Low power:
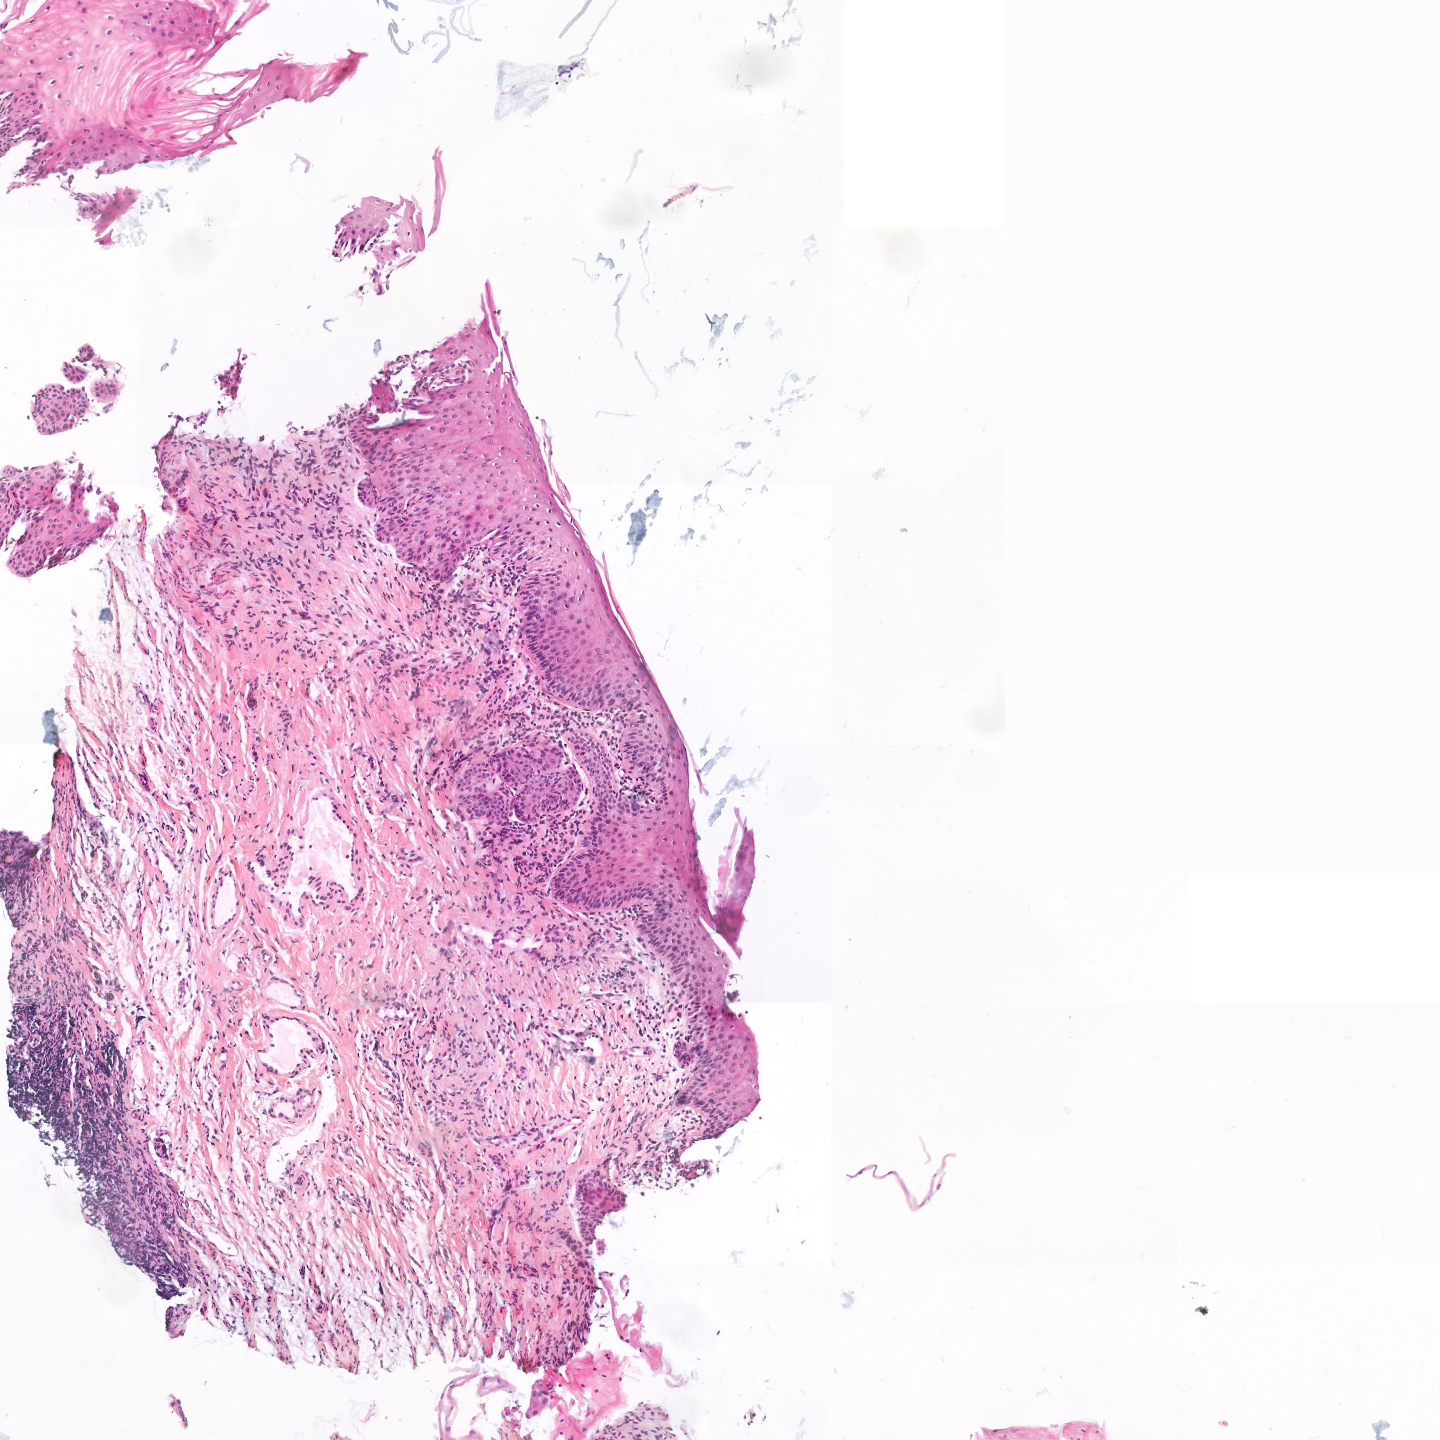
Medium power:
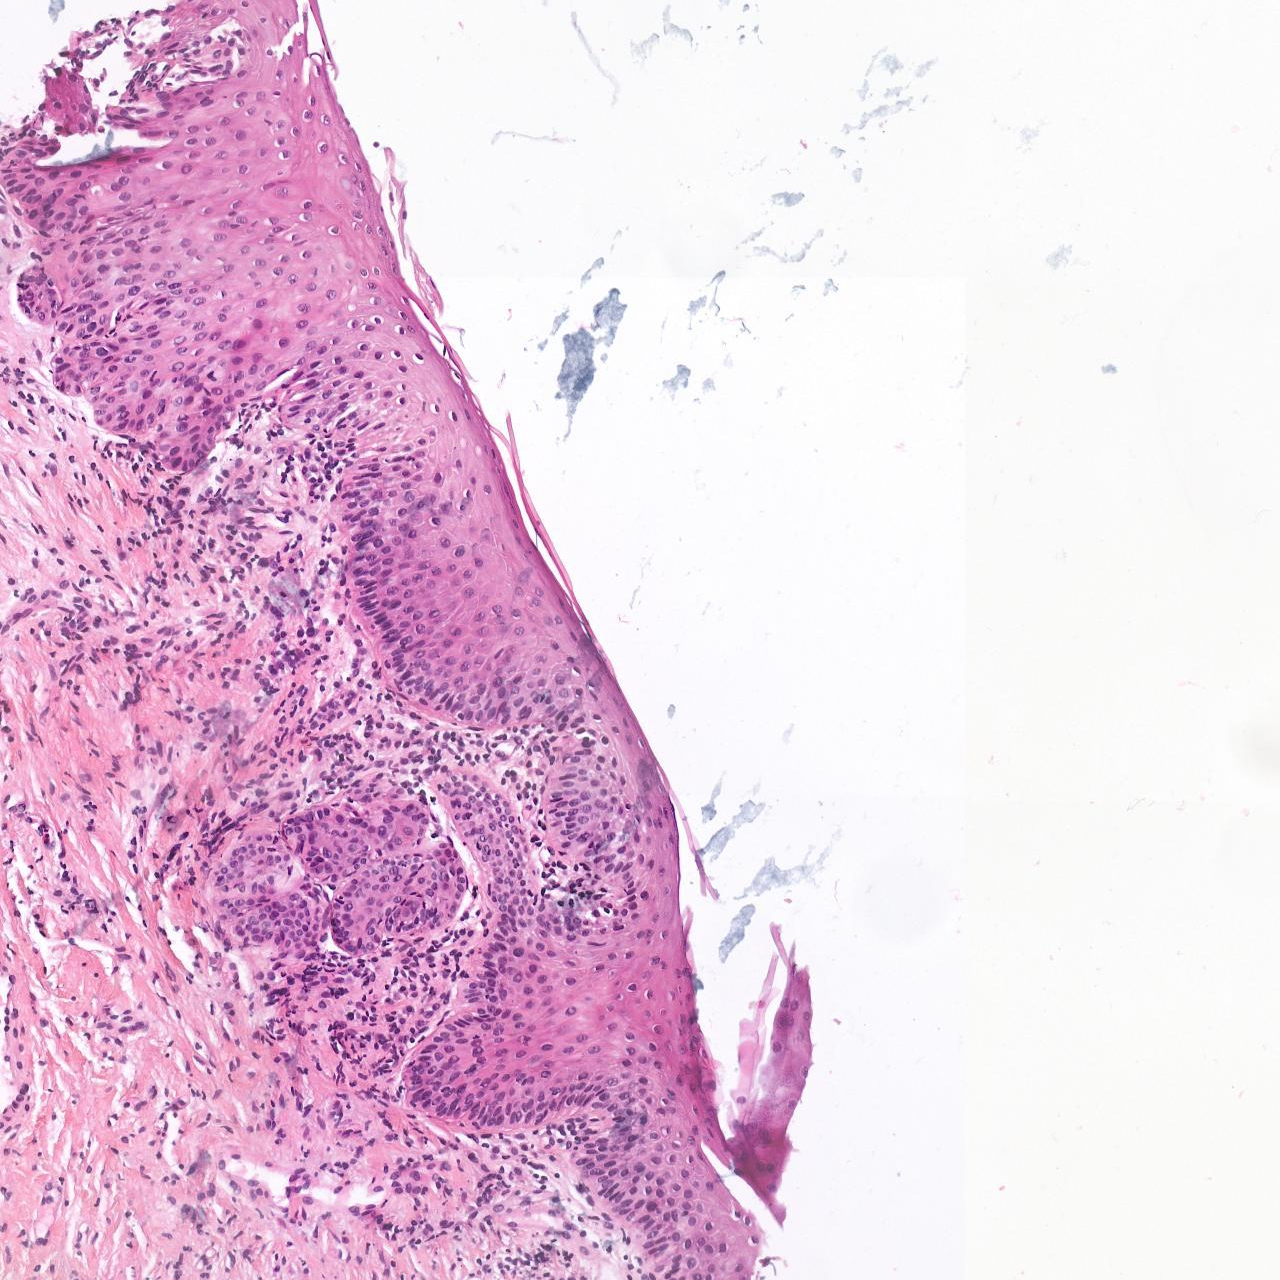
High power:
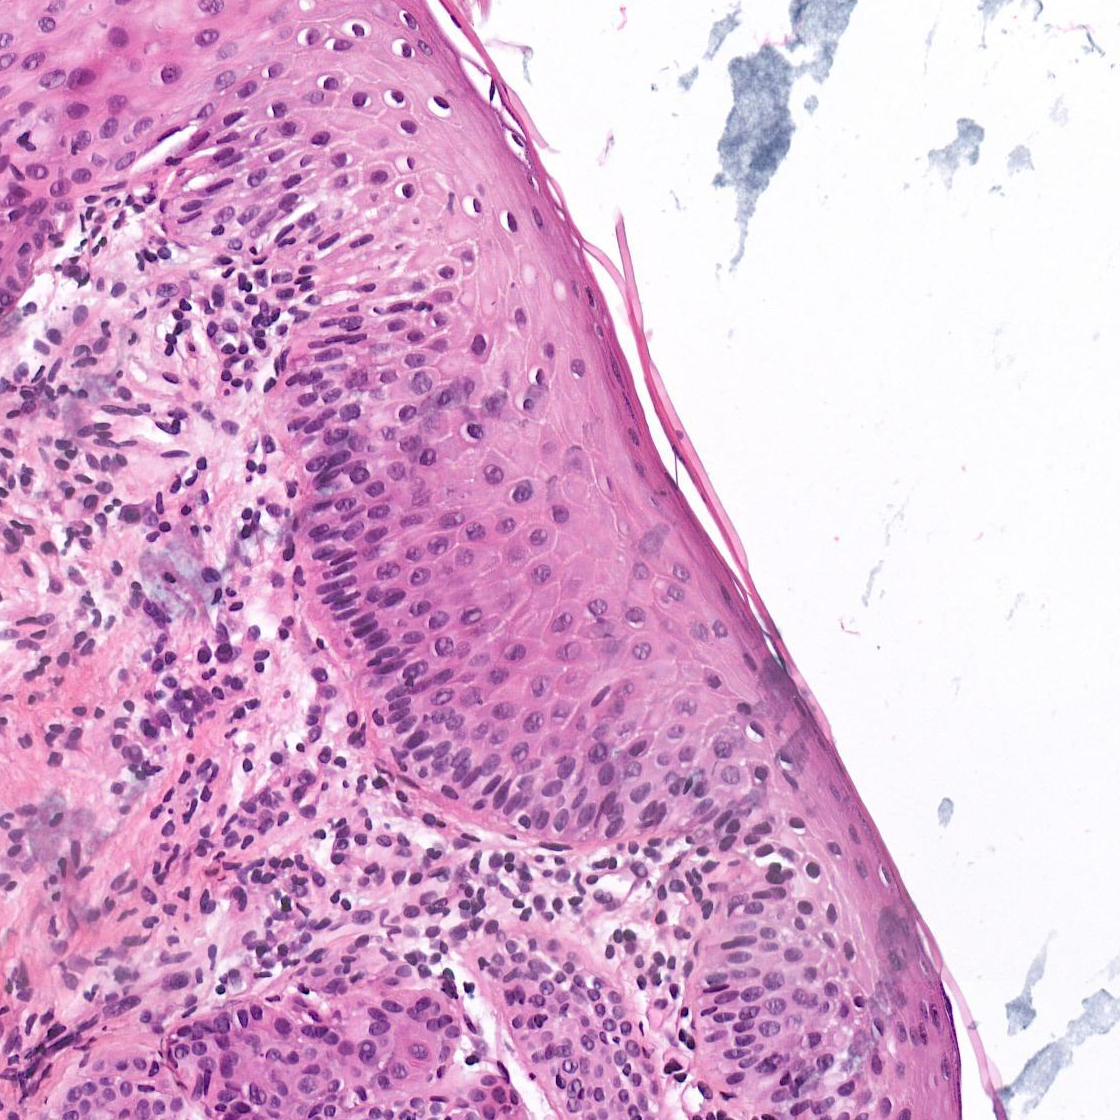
Cervical biopsy.
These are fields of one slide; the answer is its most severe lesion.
Slide grade: benign.